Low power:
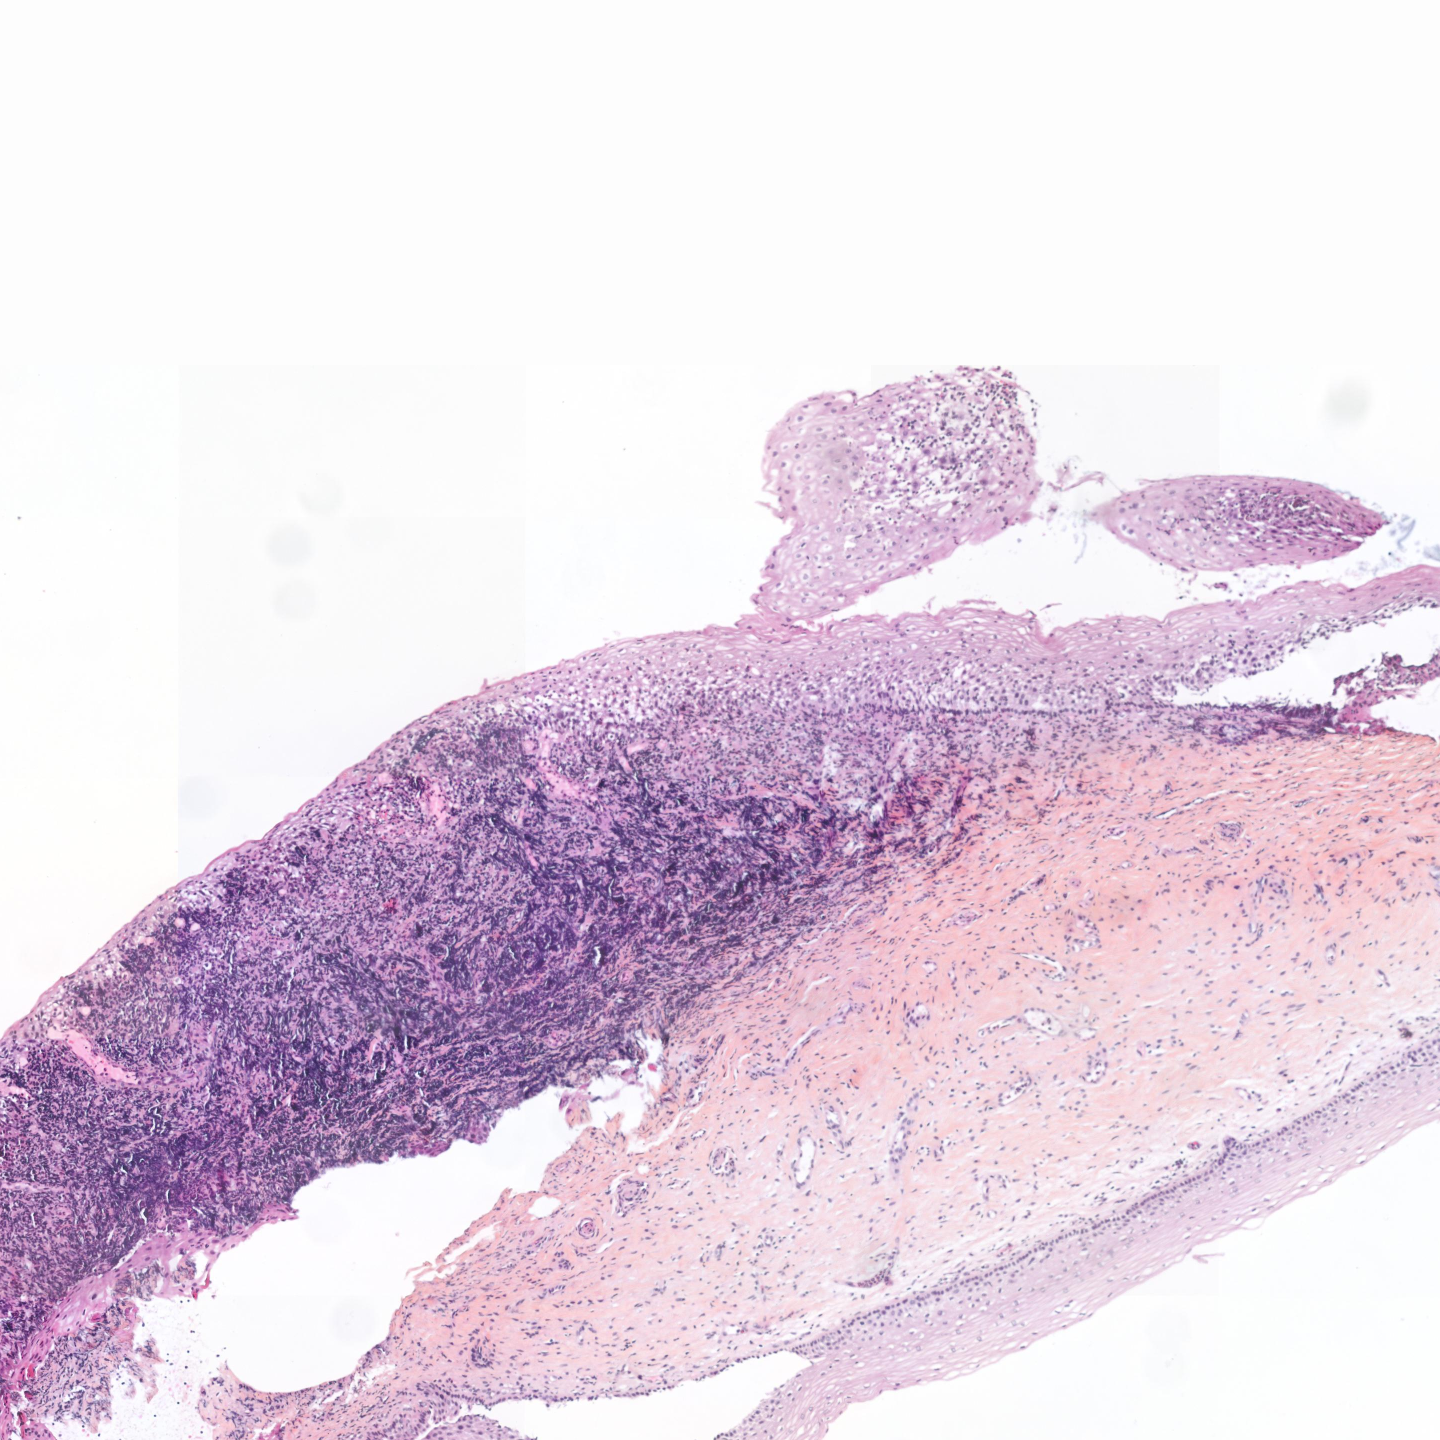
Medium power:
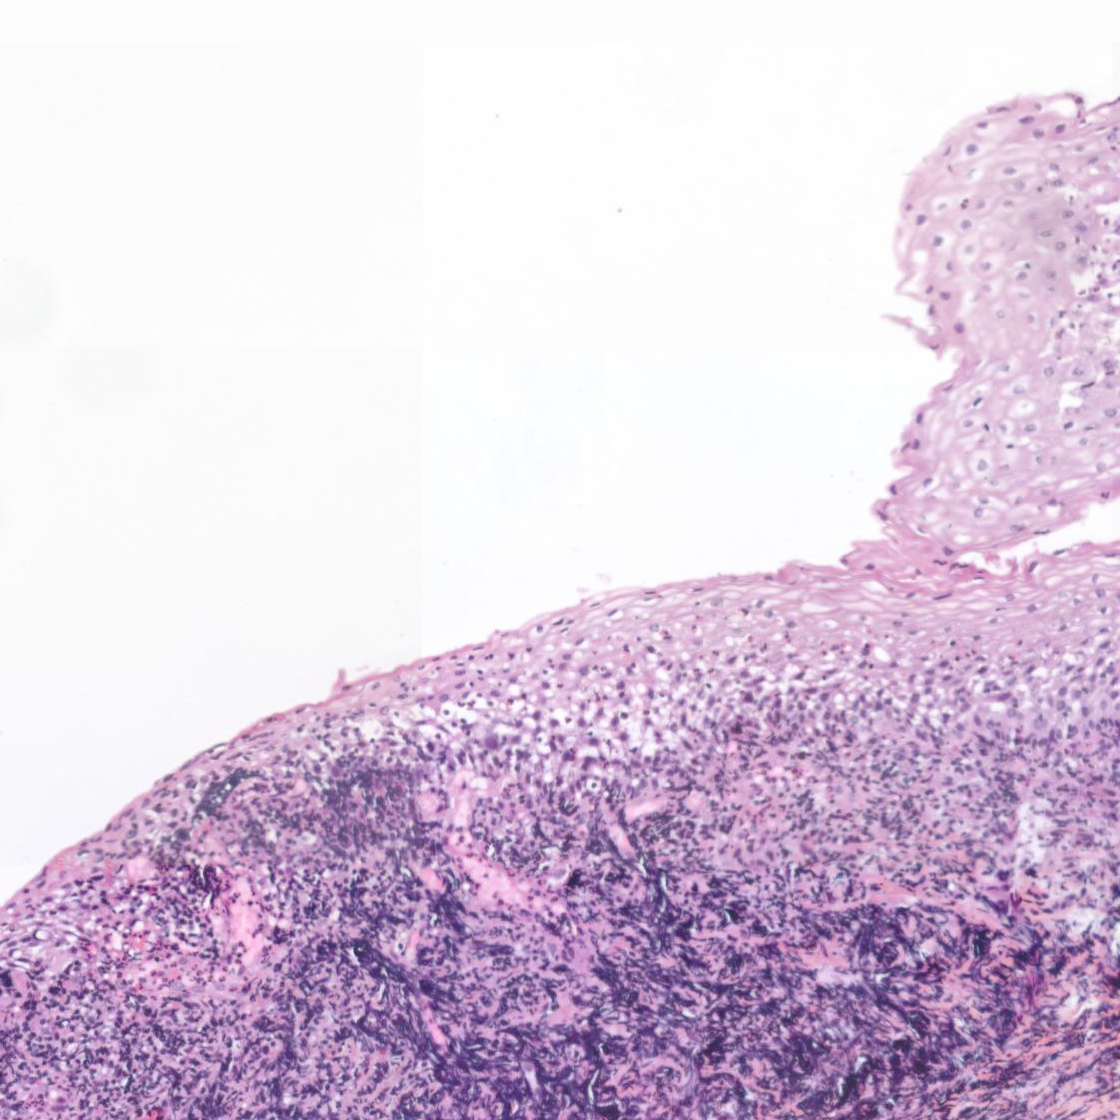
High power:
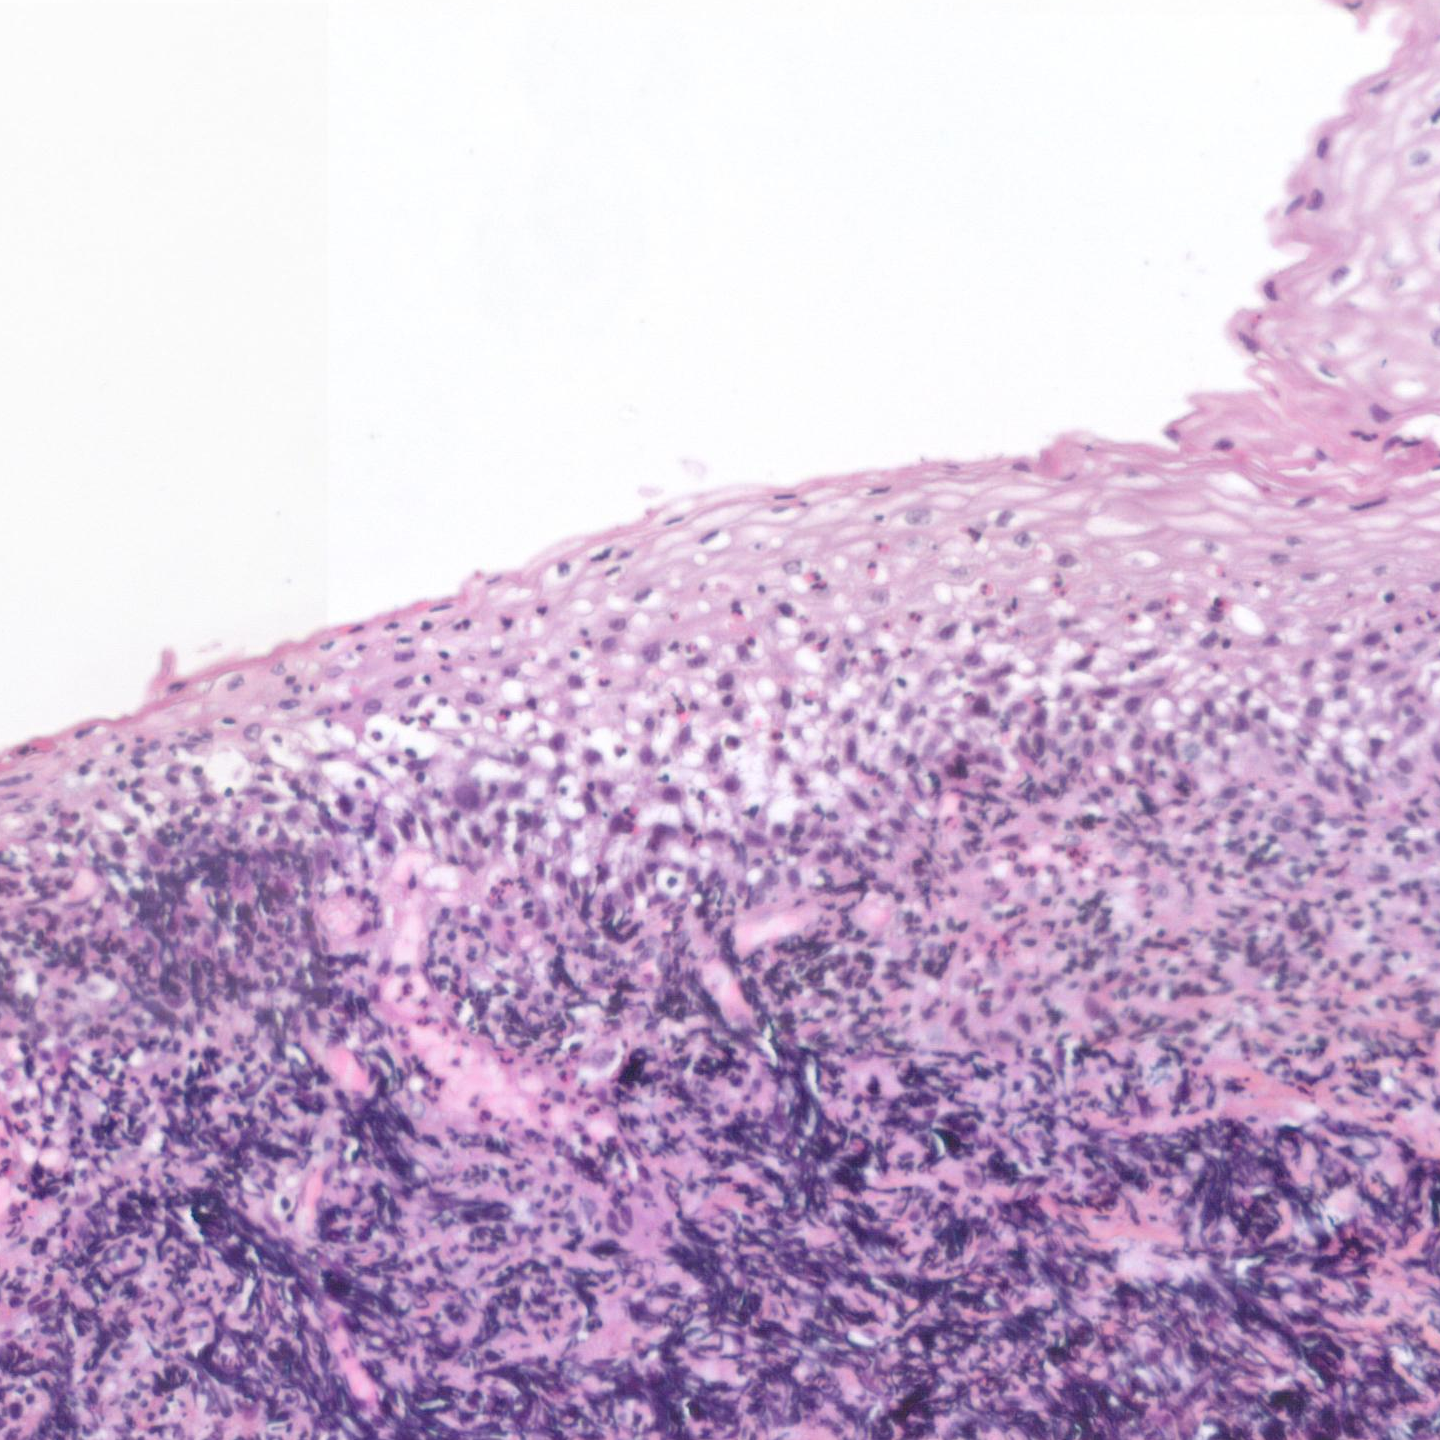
Biopsy of the uterine cervix.
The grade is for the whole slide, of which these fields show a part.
Slide grade: benign.